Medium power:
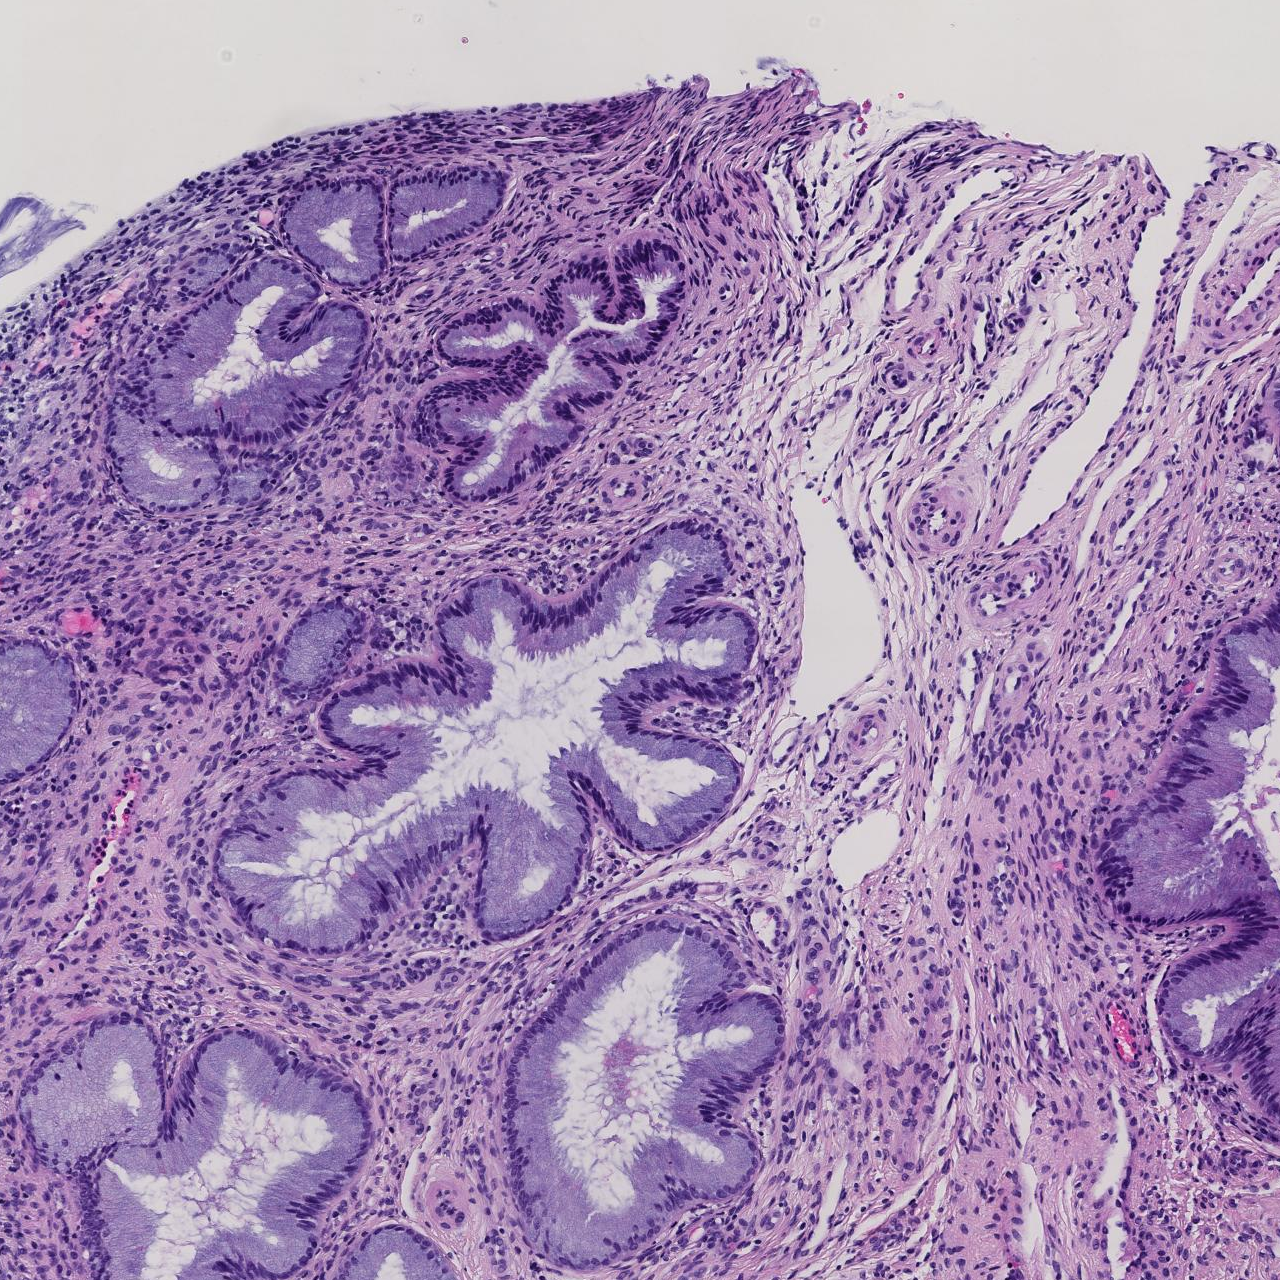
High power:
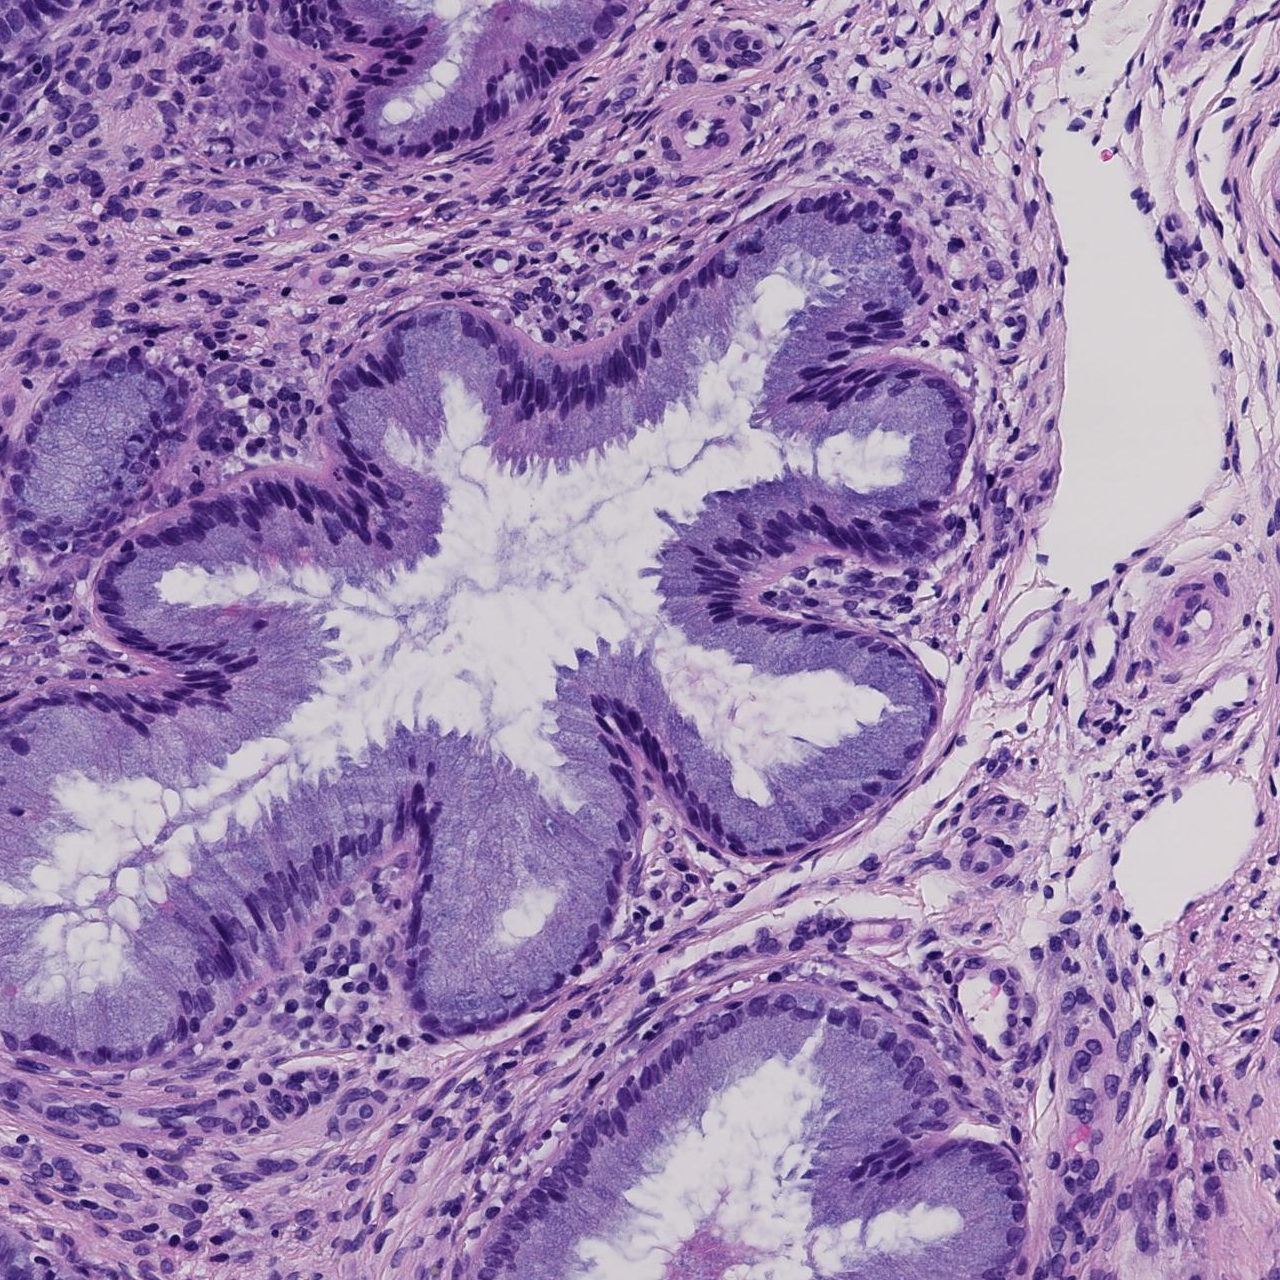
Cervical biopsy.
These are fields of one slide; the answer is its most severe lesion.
Slide grade: benign (normal or subnormal).